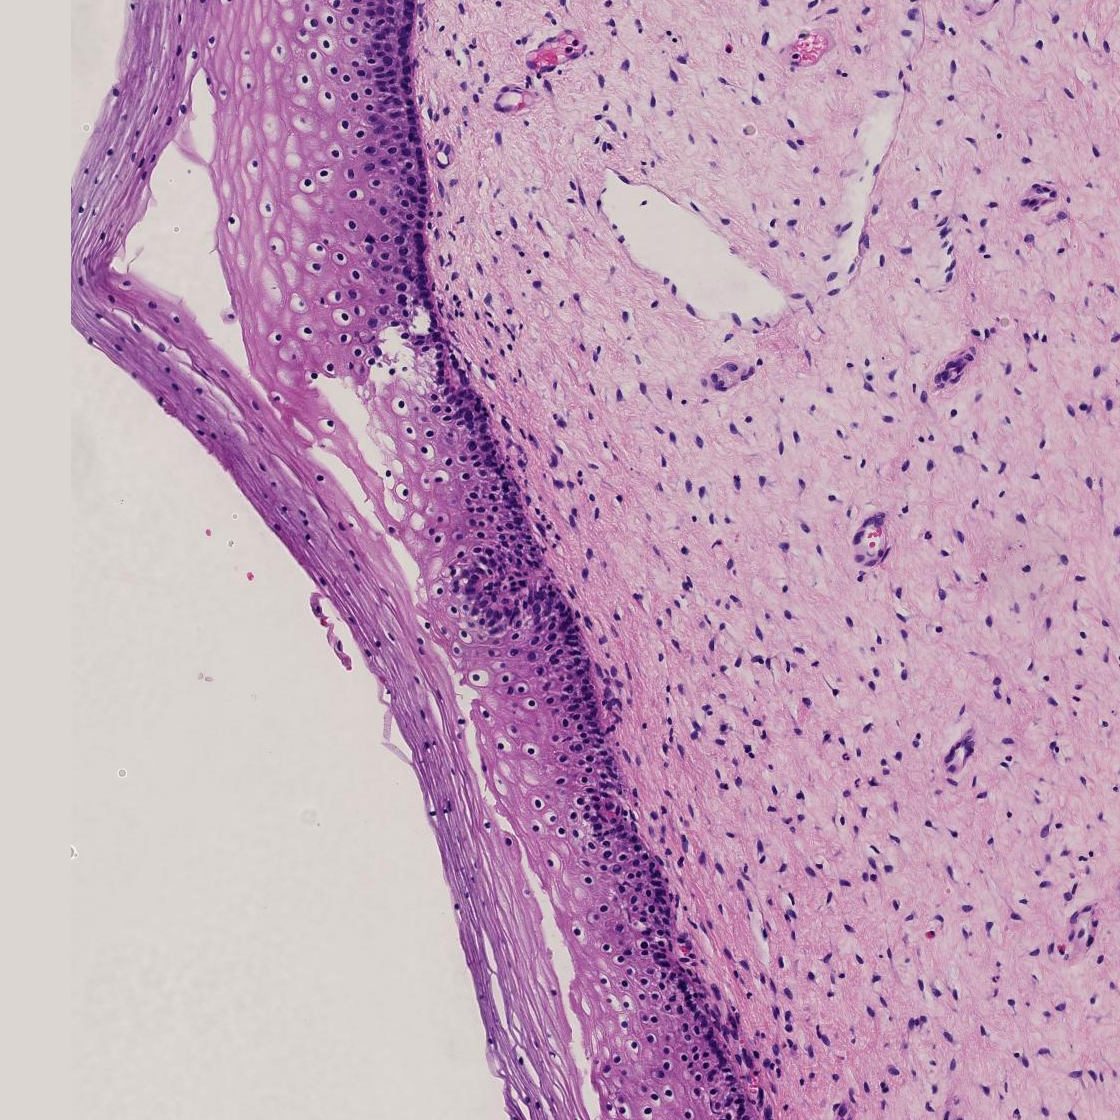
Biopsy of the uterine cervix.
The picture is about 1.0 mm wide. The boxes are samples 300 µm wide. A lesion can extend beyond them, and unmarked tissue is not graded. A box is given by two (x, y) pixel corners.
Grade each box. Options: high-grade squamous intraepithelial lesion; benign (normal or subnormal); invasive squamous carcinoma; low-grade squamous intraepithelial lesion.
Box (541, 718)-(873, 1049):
Benign (normal or subnormal).
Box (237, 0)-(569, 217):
Benign (normal or subnormal).